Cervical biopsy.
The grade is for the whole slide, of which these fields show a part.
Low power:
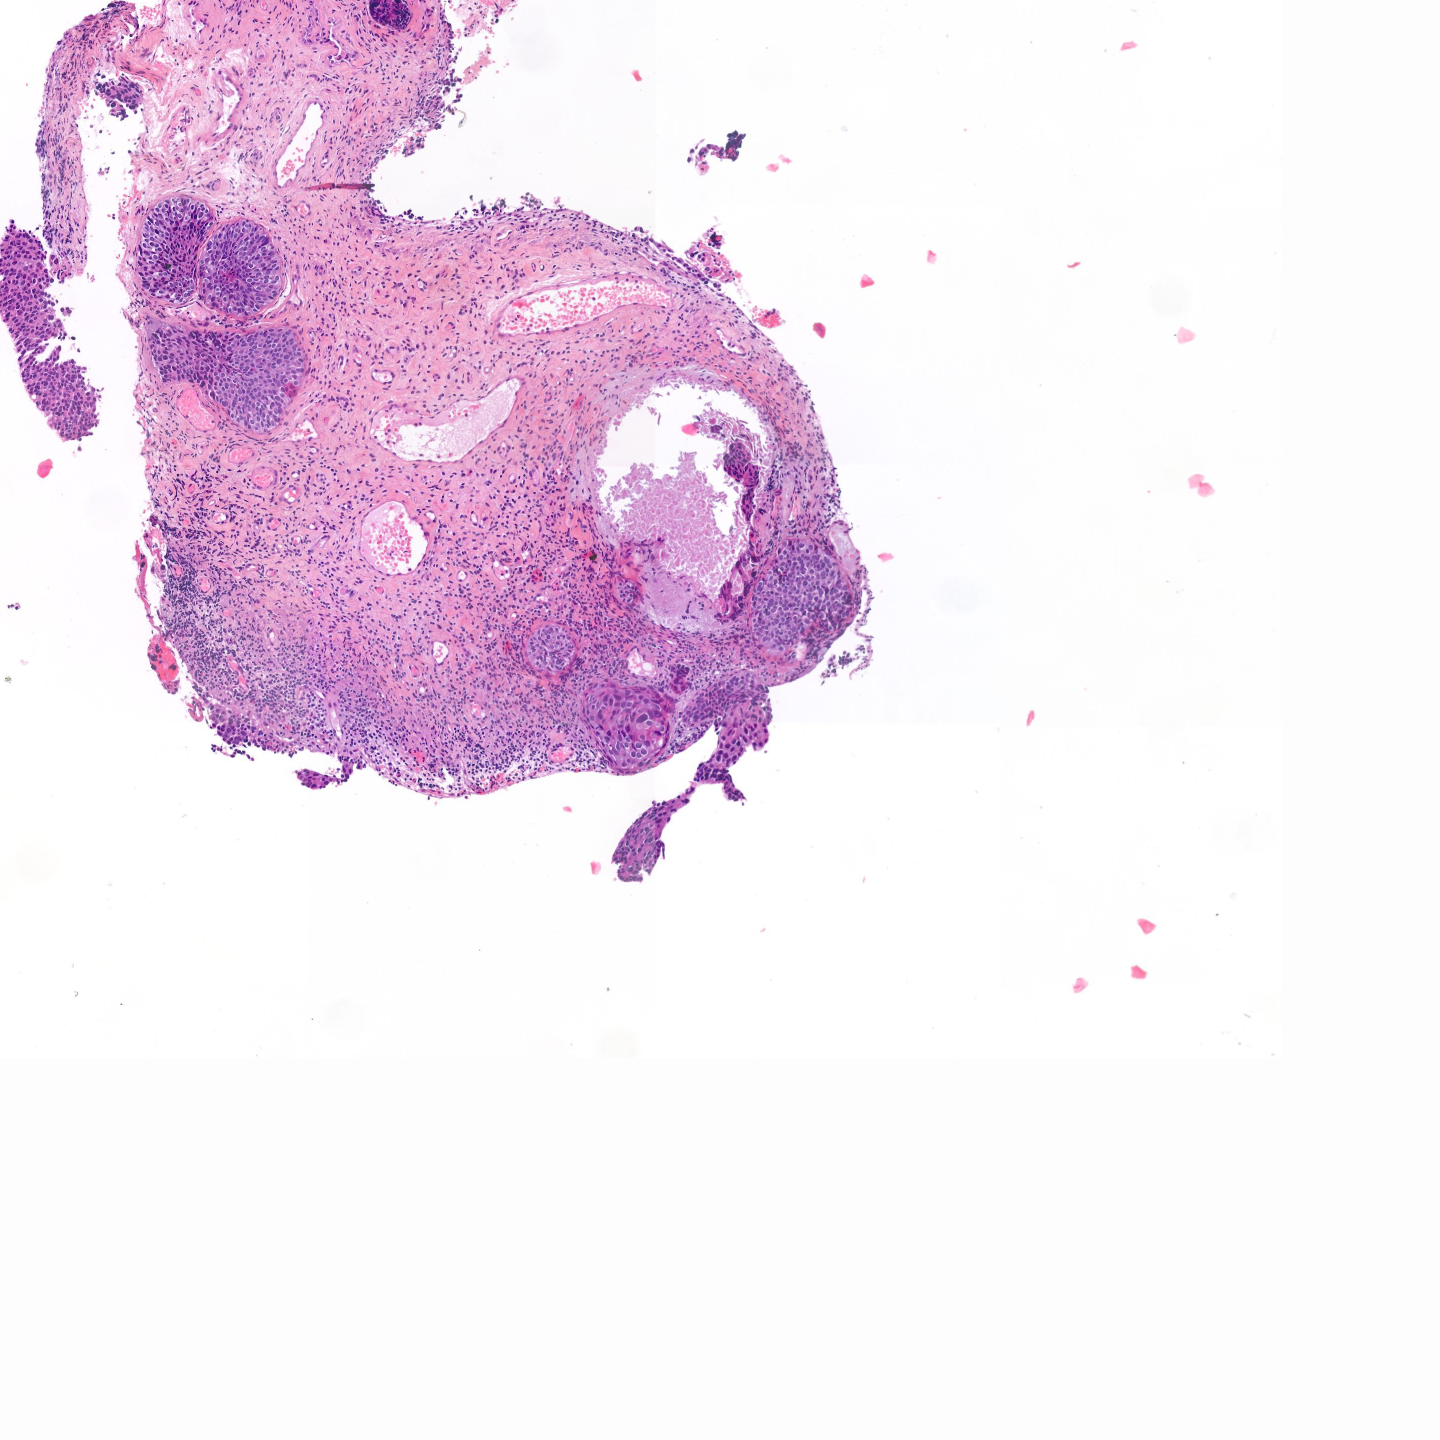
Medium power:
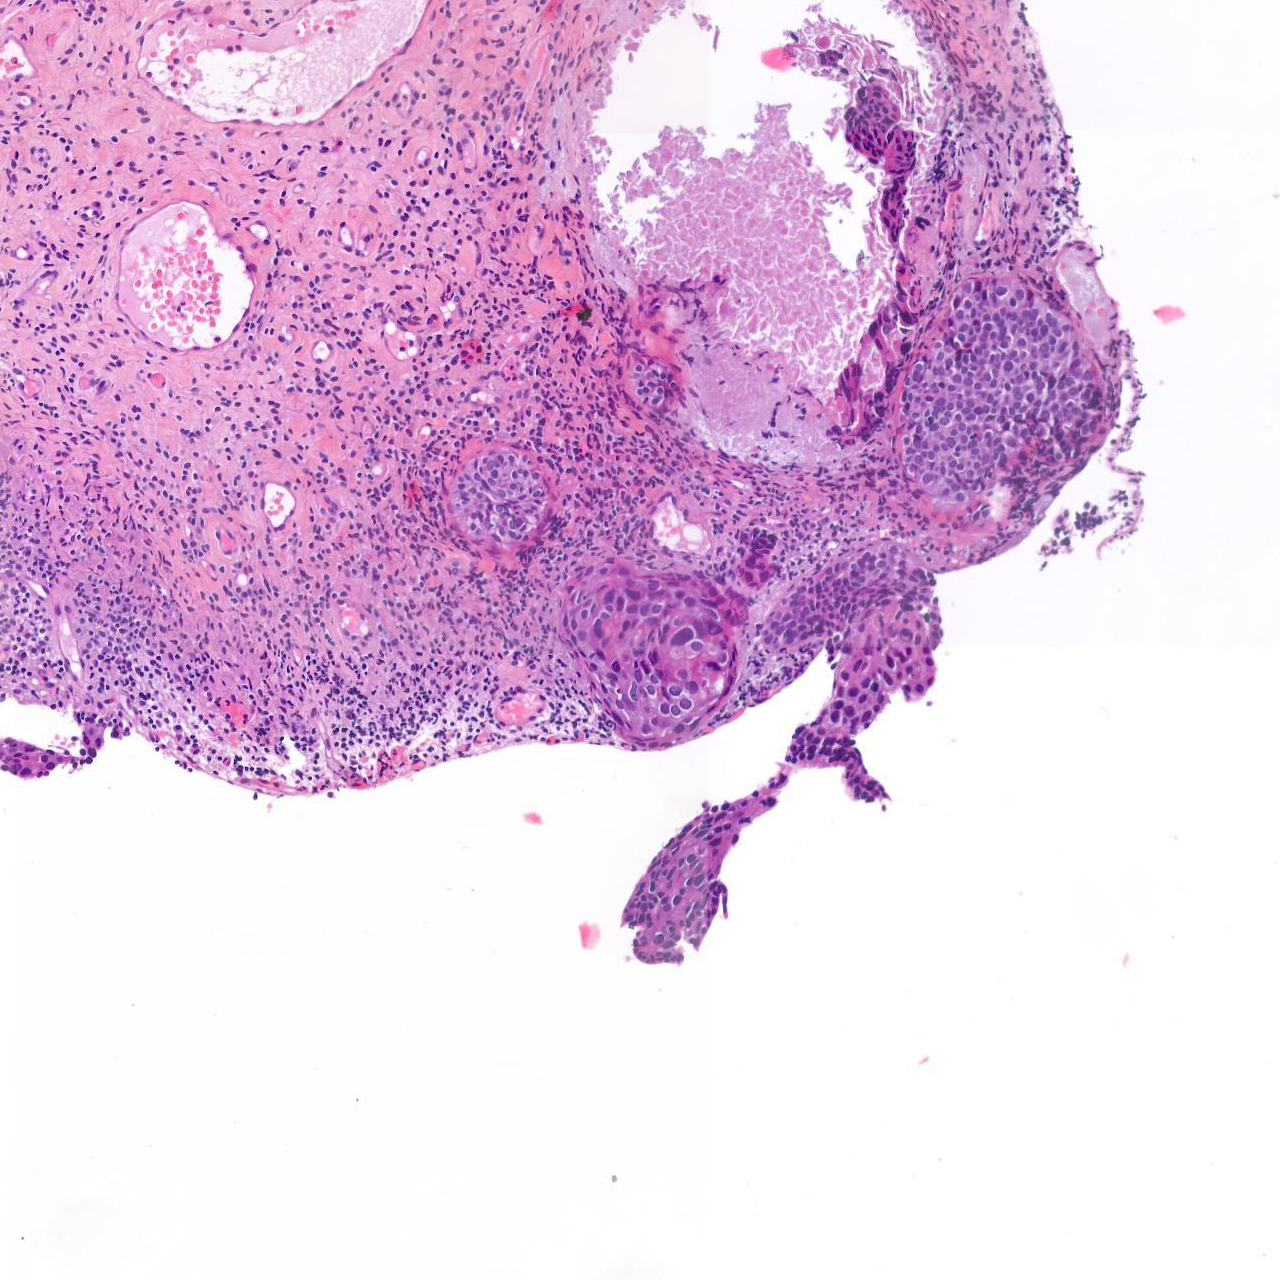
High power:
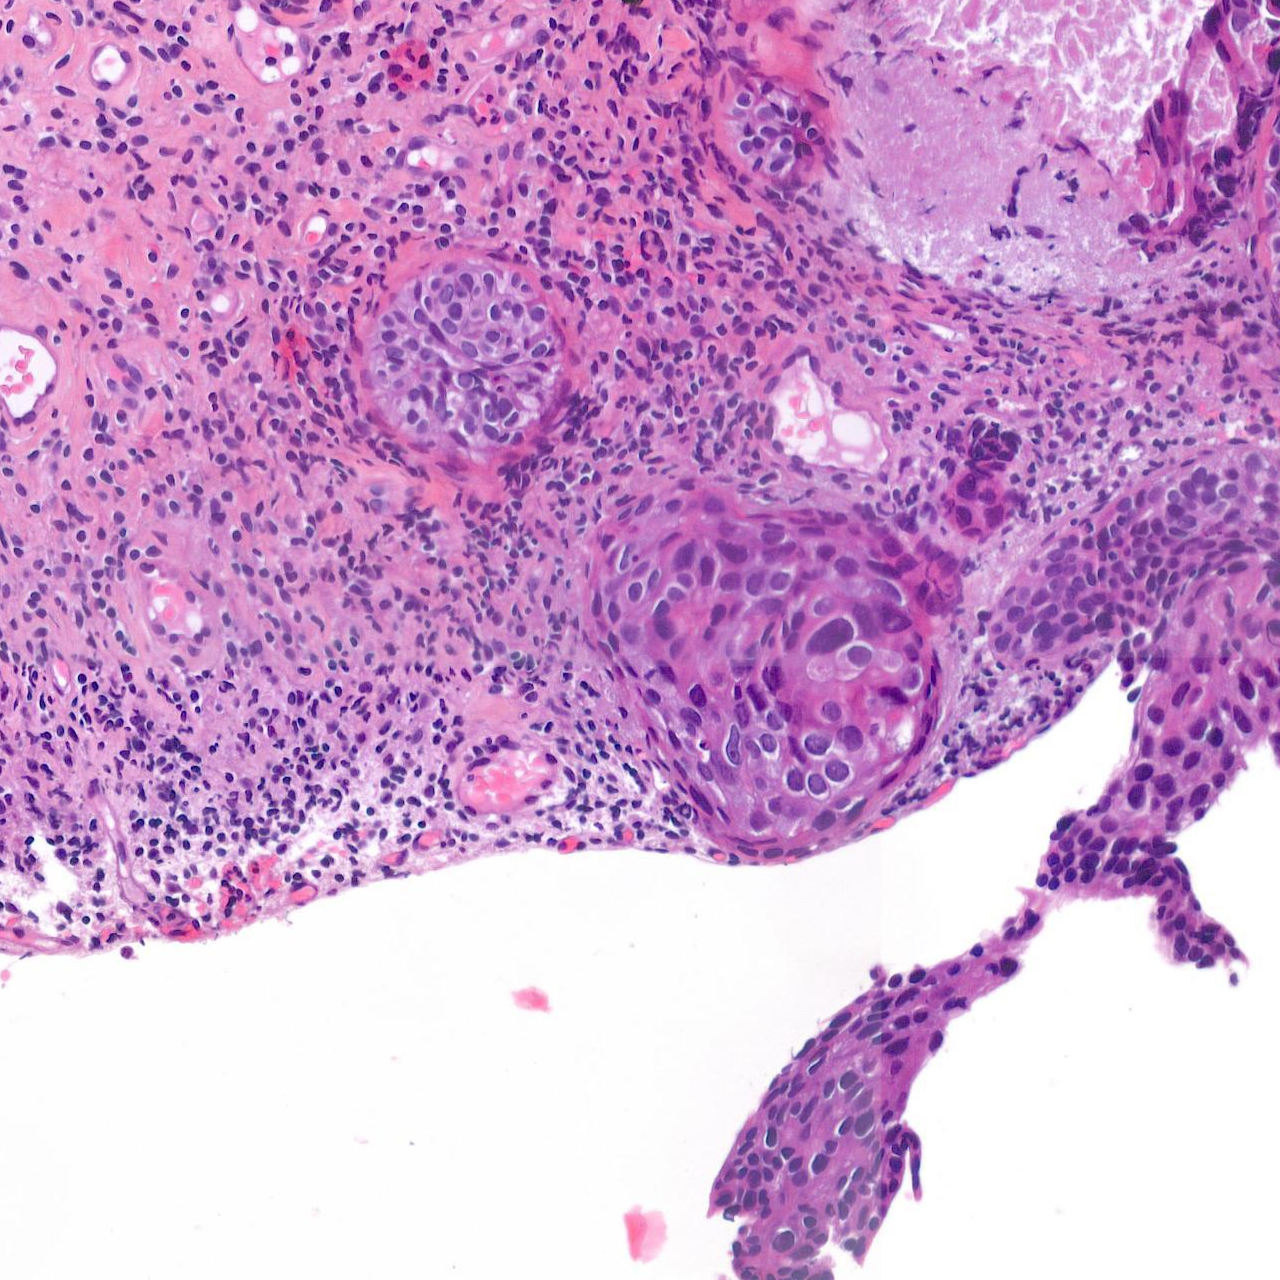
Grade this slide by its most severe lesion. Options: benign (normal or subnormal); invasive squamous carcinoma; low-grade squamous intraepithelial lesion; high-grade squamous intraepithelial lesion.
Invasive squamous carcinoma.